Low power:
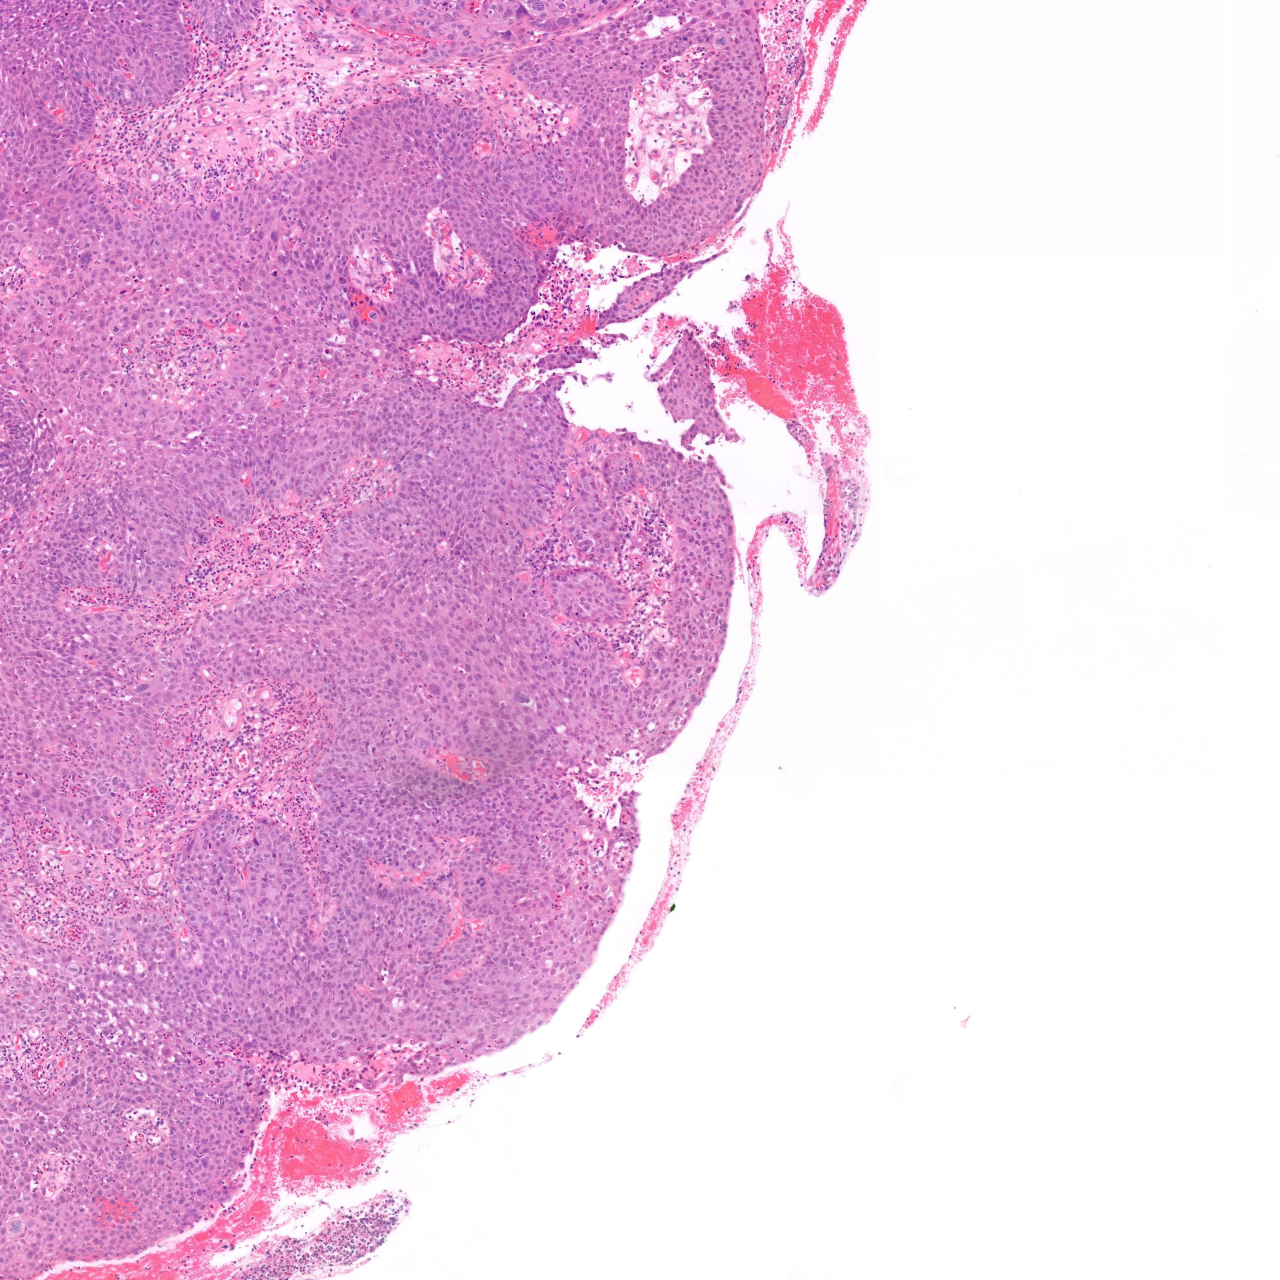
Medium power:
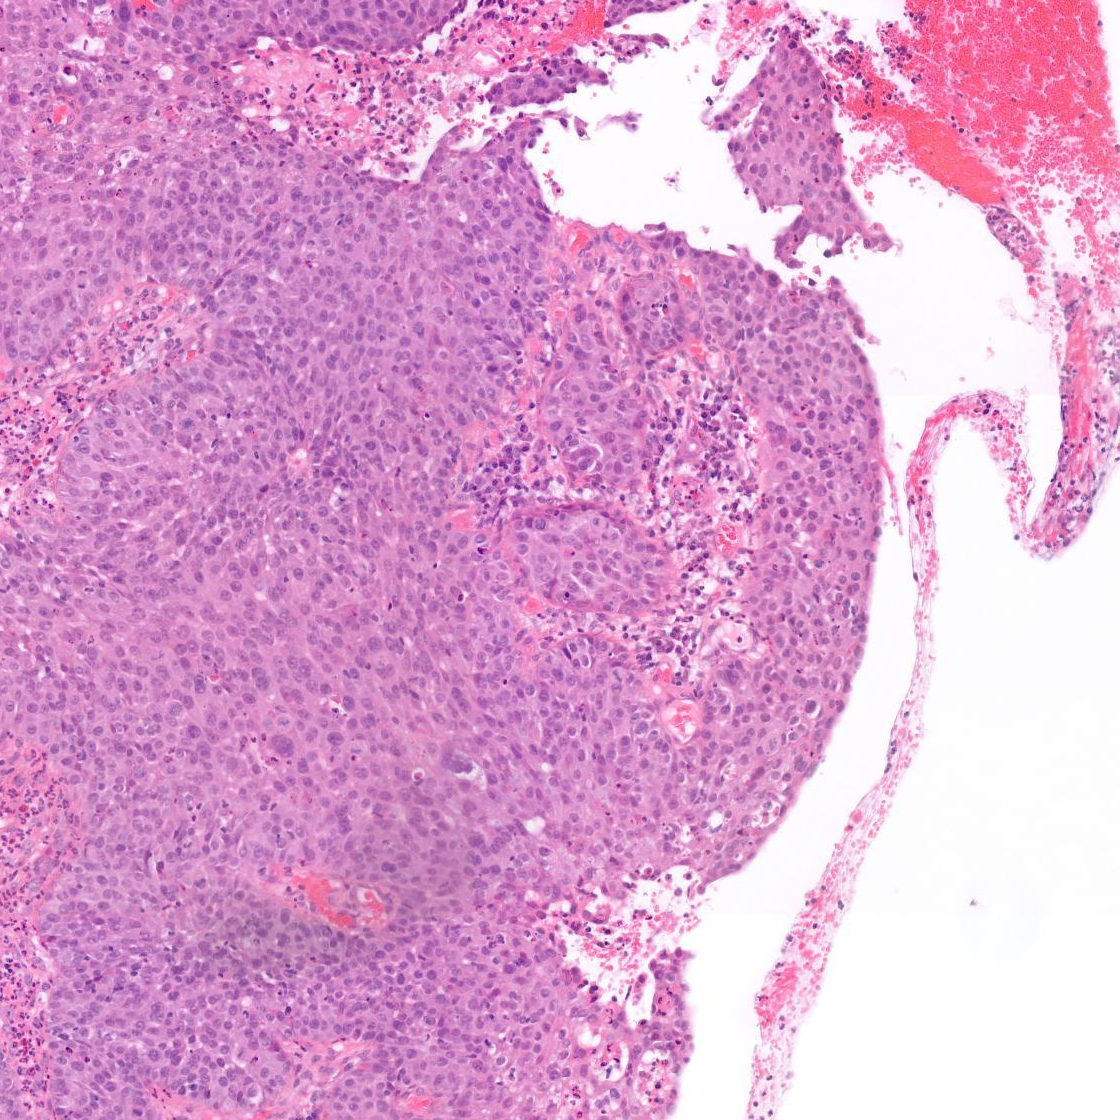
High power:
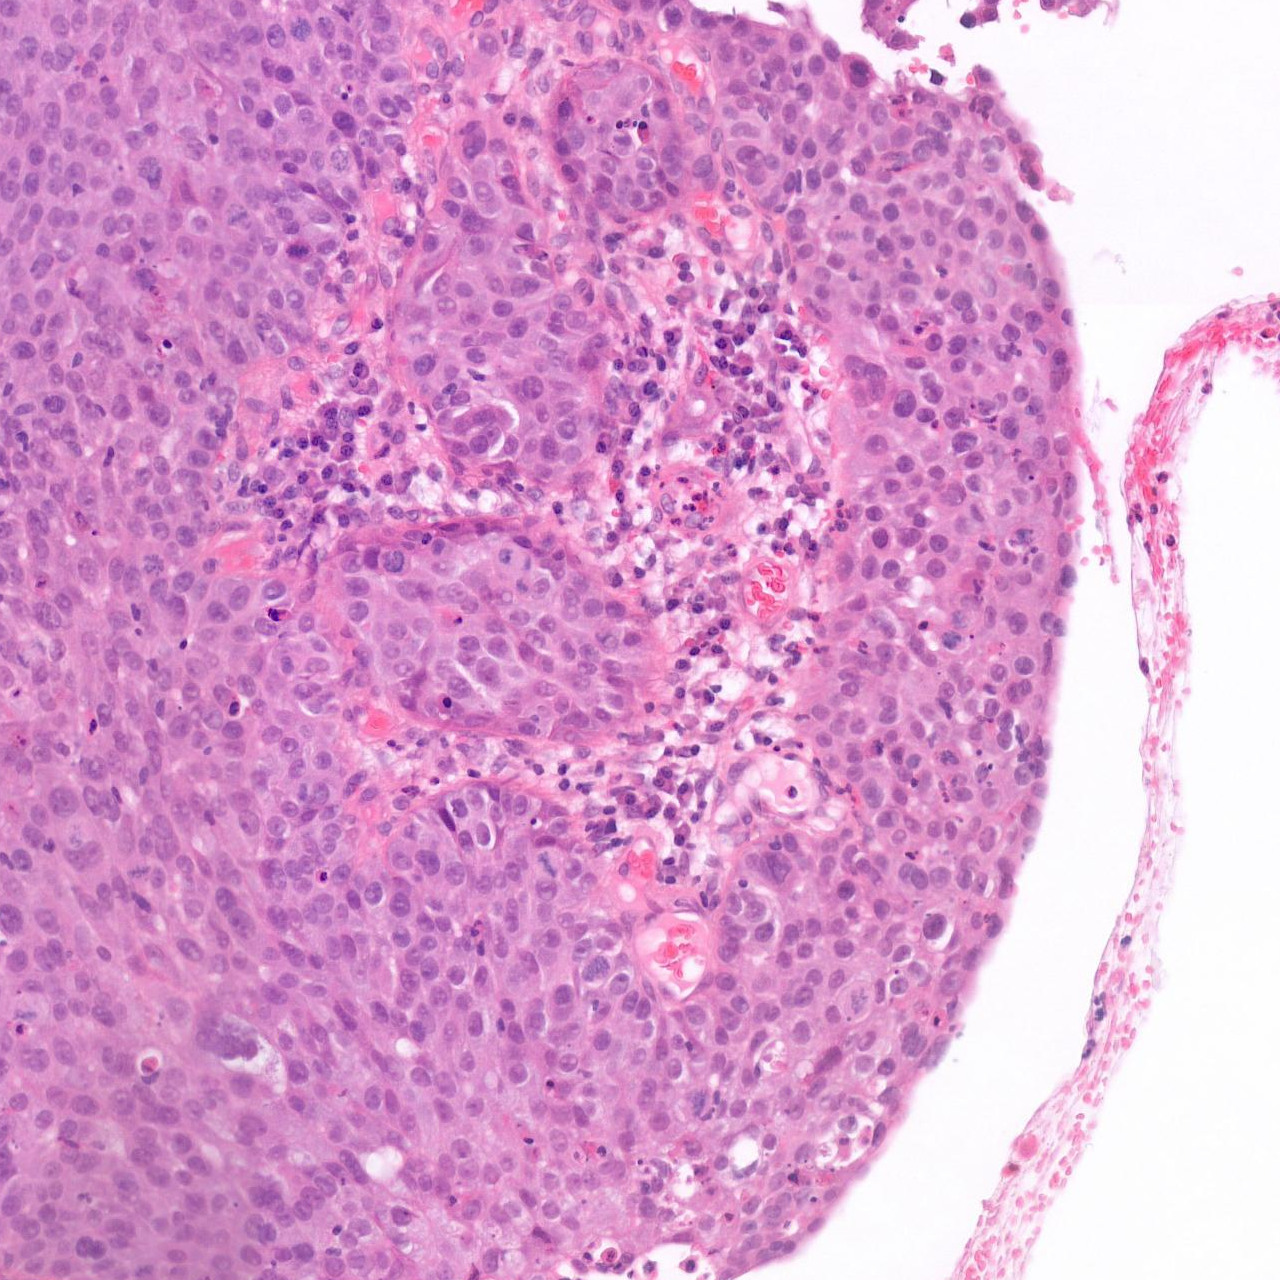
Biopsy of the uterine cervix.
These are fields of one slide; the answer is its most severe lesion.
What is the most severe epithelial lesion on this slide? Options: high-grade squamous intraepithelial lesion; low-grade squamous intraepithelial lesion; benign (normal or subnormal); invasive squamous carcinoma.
Invasive squamous carcinoma.